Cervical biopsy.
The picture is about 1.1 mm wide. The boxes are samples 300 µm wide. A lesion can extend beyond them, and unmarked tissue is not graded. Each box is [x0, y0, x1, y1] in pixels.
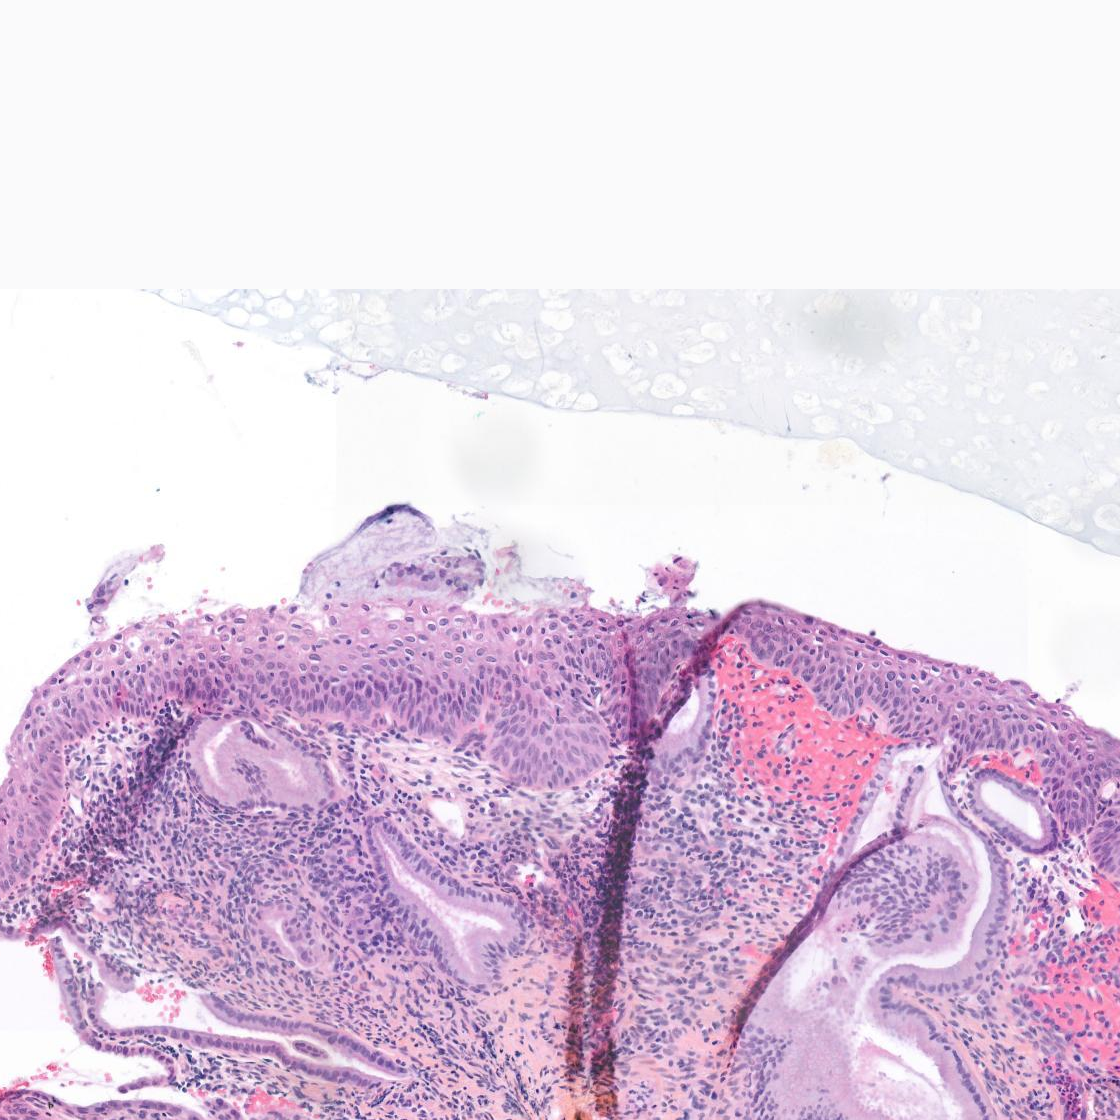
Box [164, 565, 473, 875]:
LSIL (low-grade squamous intraepithelial lesion).
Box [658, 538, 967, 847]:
LSIL (low-grade squamous intraepithelial lesion).